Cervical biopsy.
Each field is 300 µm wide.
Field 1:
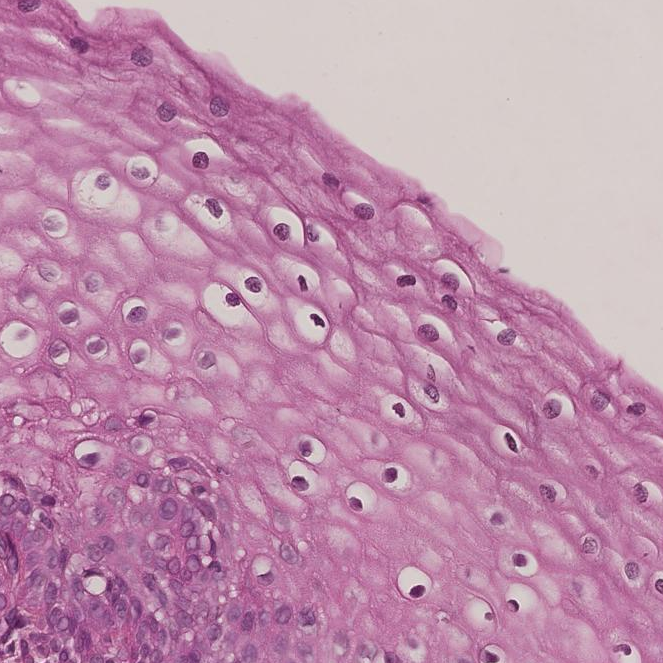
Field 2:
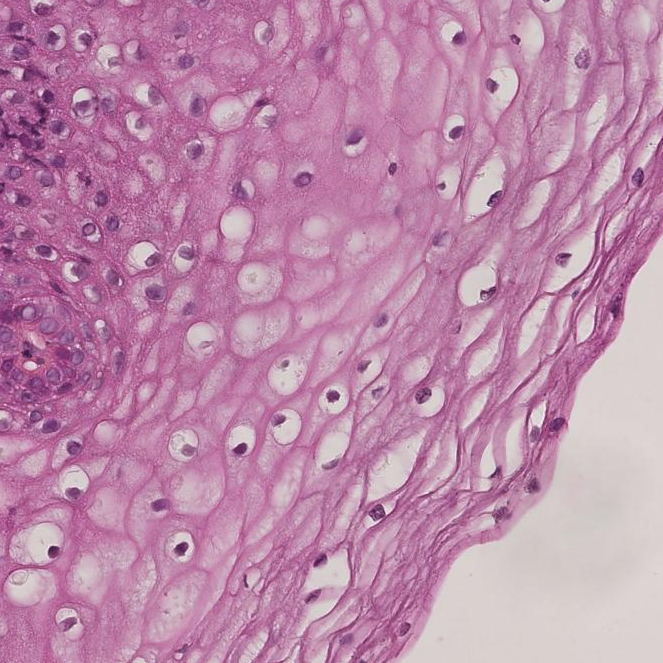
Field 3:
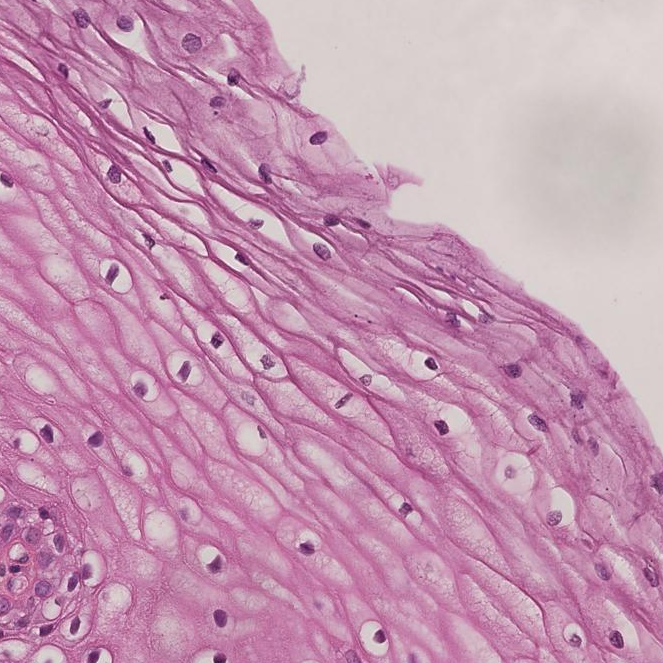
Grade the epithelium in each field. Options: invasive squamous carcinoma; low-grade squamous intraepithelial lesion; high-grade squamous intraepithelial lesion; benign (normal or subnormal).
Field 1: benign (normal or subnormal).
Field 2: benign (normal or subnormal).
Field 3: benign (normal or subnormal).